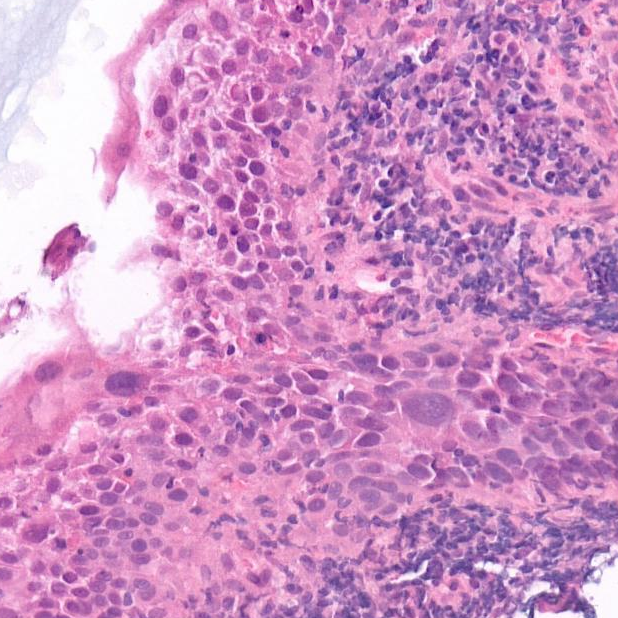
Cervical biopsy.
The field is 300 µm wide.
LSIL (low-grade squamous intraepithelial lesion).